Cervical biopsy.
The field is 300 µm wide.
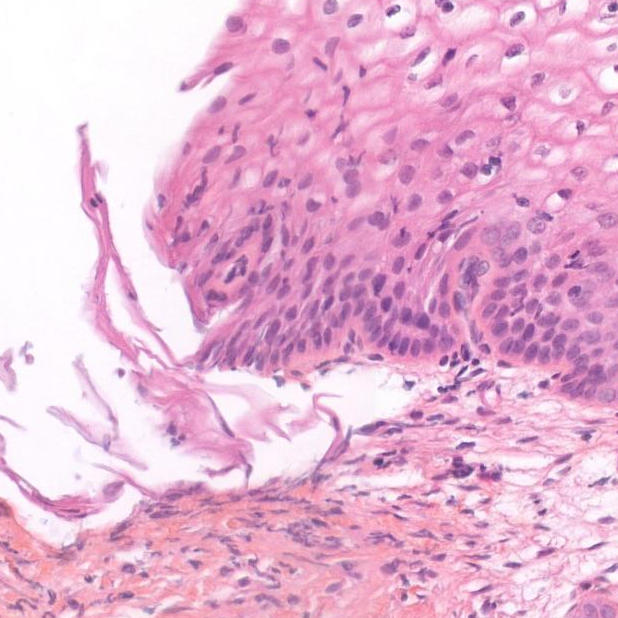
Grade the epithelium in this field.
Benign.